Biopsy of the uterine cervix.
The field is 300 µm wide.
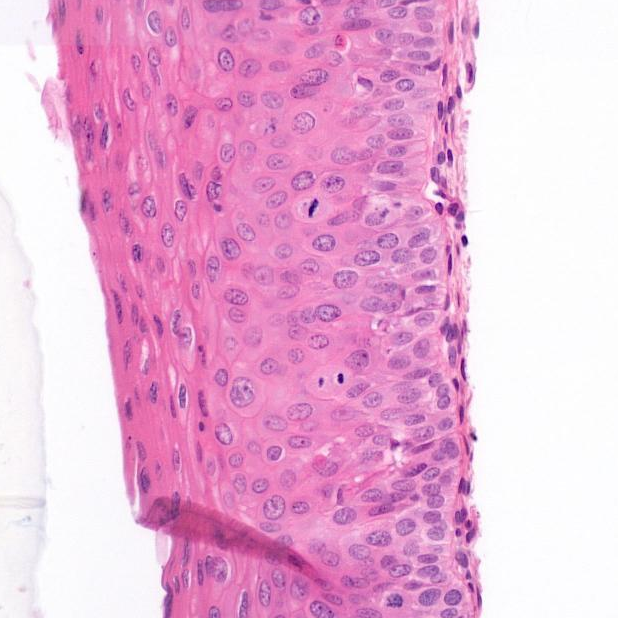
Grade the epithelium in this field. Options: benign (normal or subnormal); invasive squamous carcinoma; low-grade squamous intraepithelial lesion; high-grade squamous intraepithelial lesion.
Low-grade squamous intraepithelial lesion.